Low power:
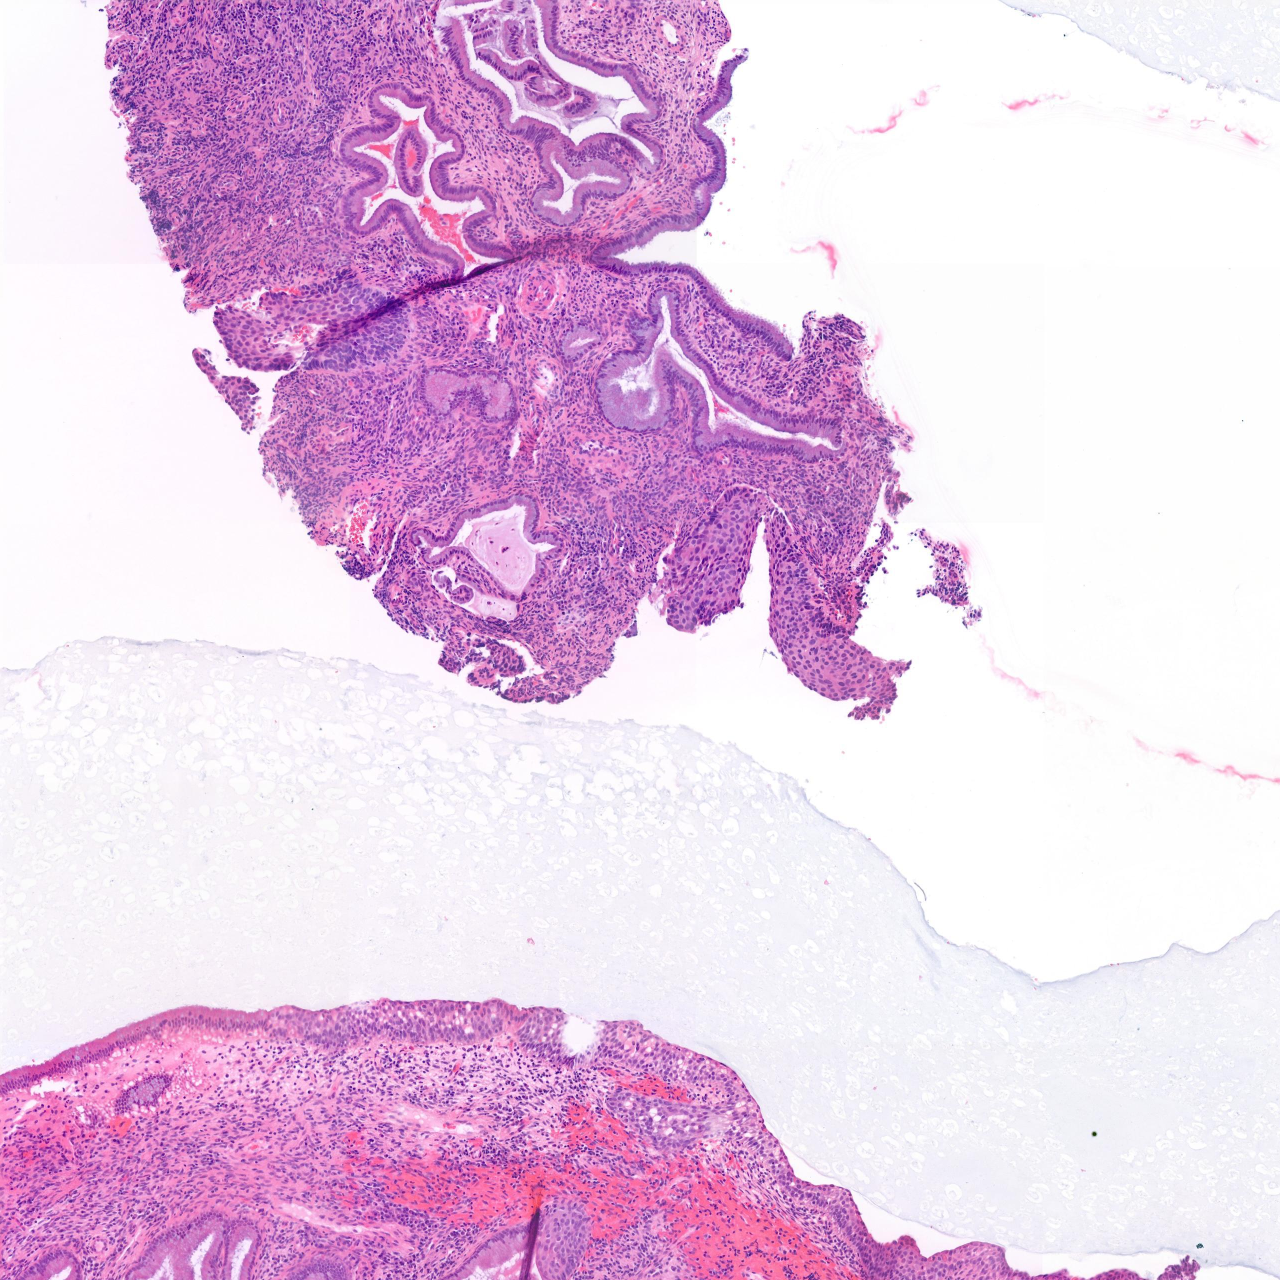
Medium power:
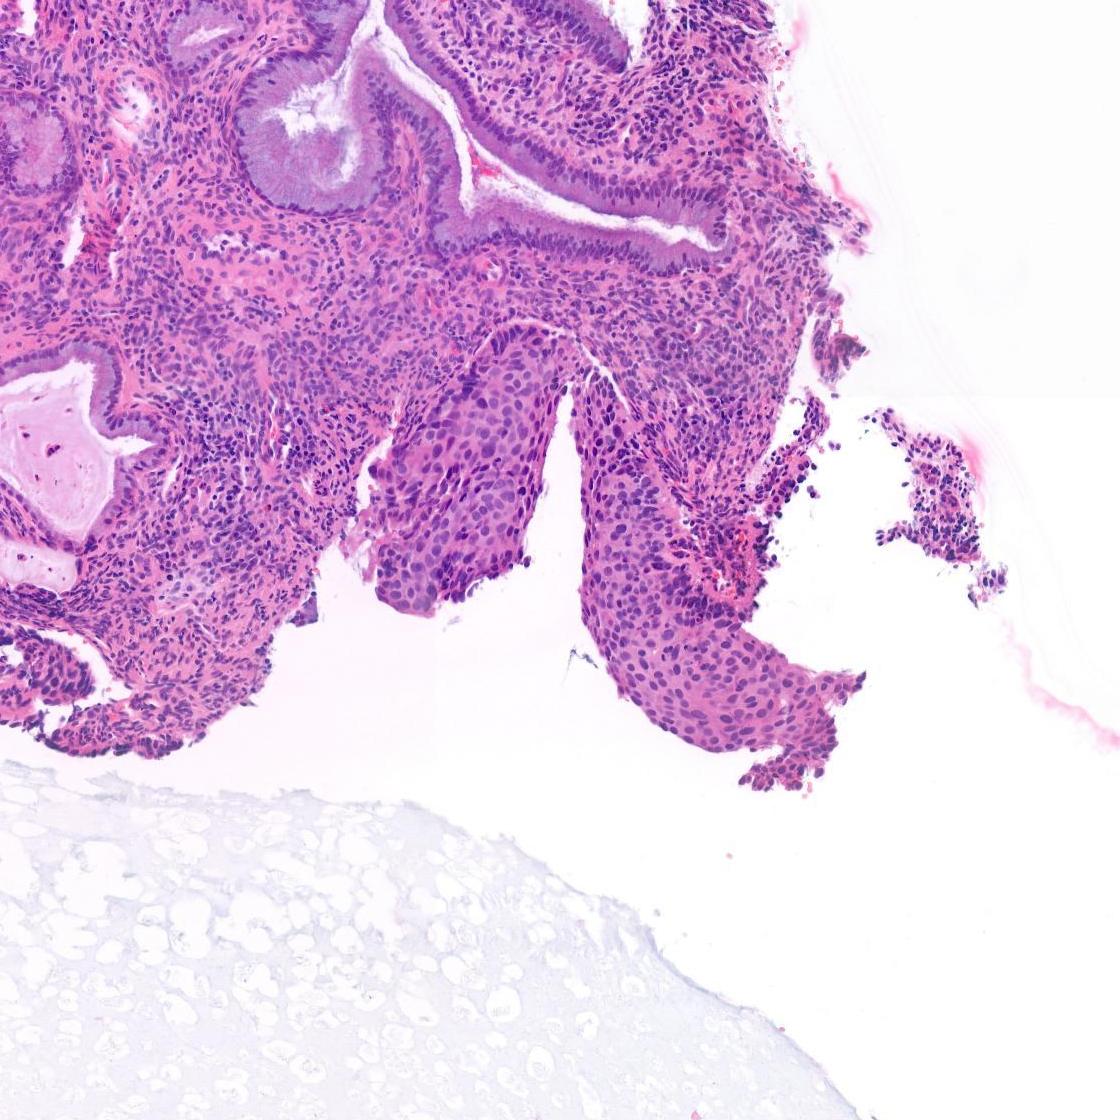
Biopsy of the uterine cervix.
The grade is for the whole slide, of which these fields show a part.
High-grade squamous intraepithelial lesion.